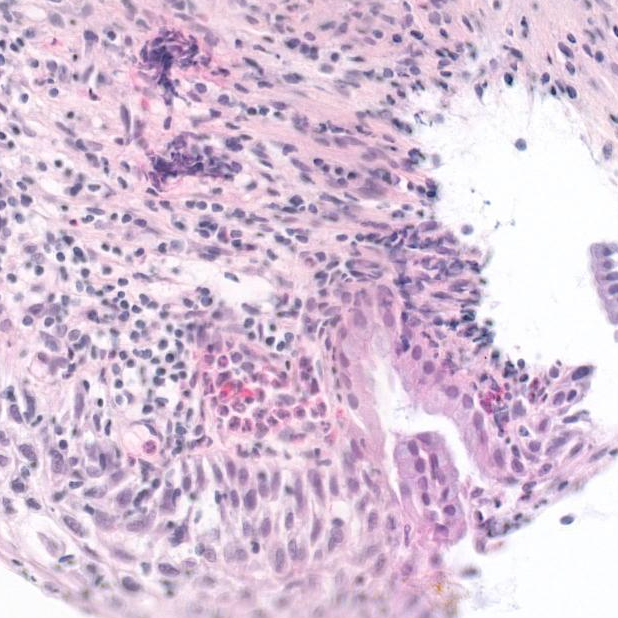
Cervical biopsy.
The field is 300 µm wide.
High-grade squamous intraepithelial lesion.